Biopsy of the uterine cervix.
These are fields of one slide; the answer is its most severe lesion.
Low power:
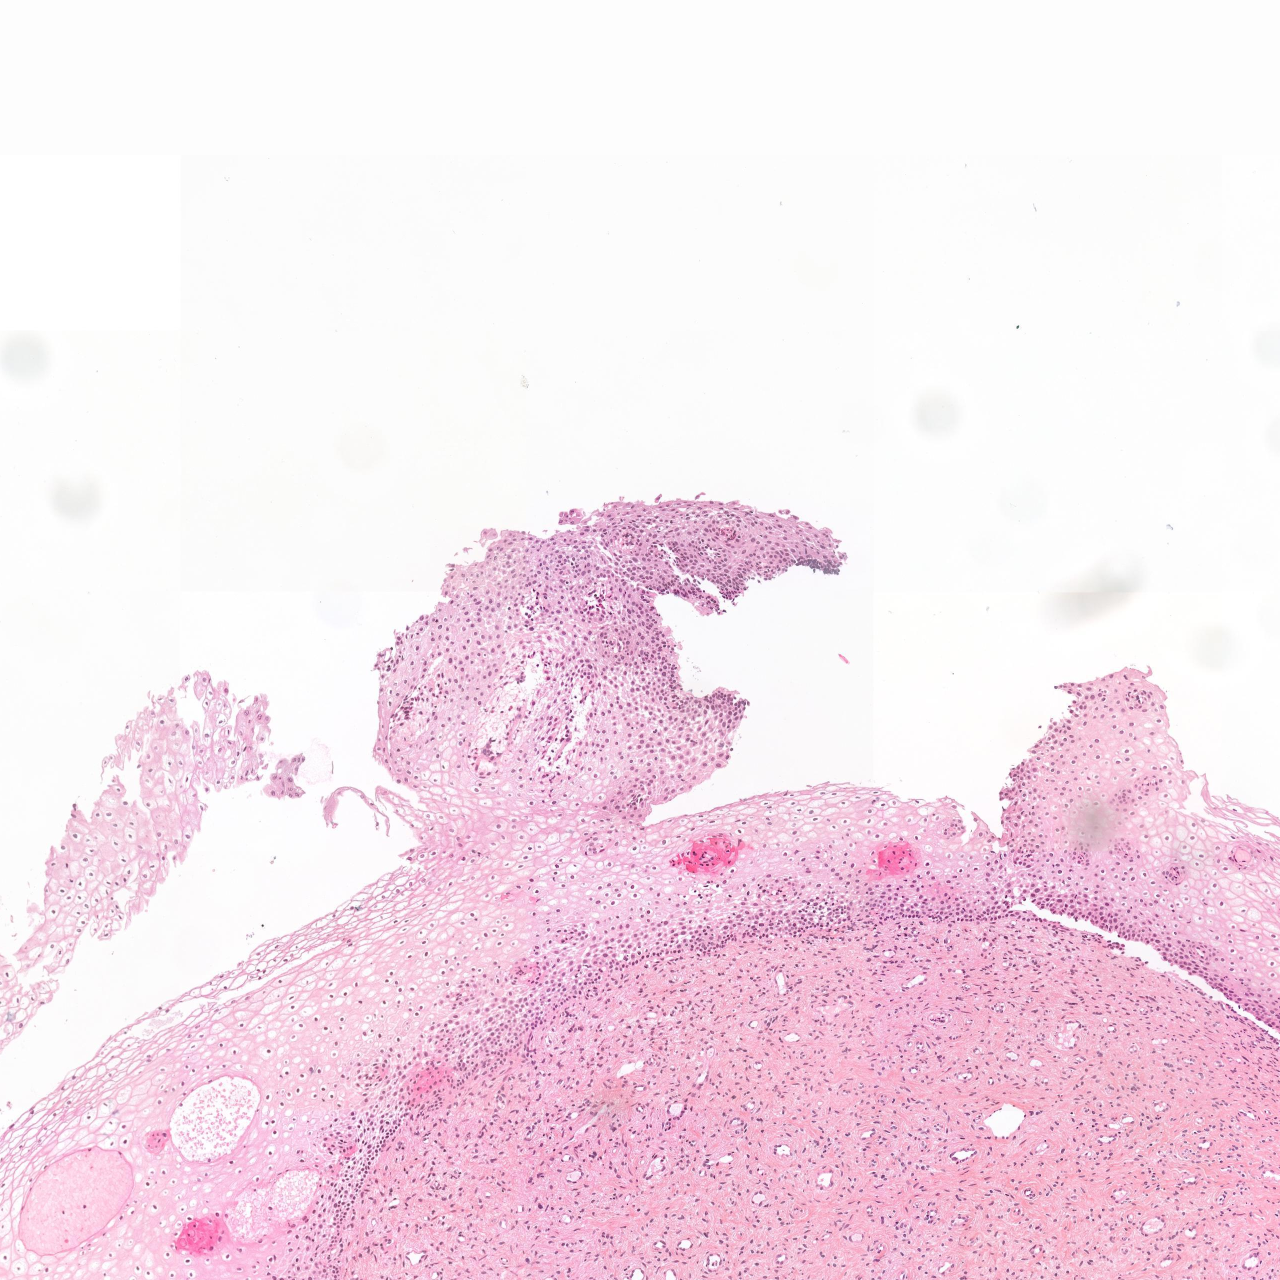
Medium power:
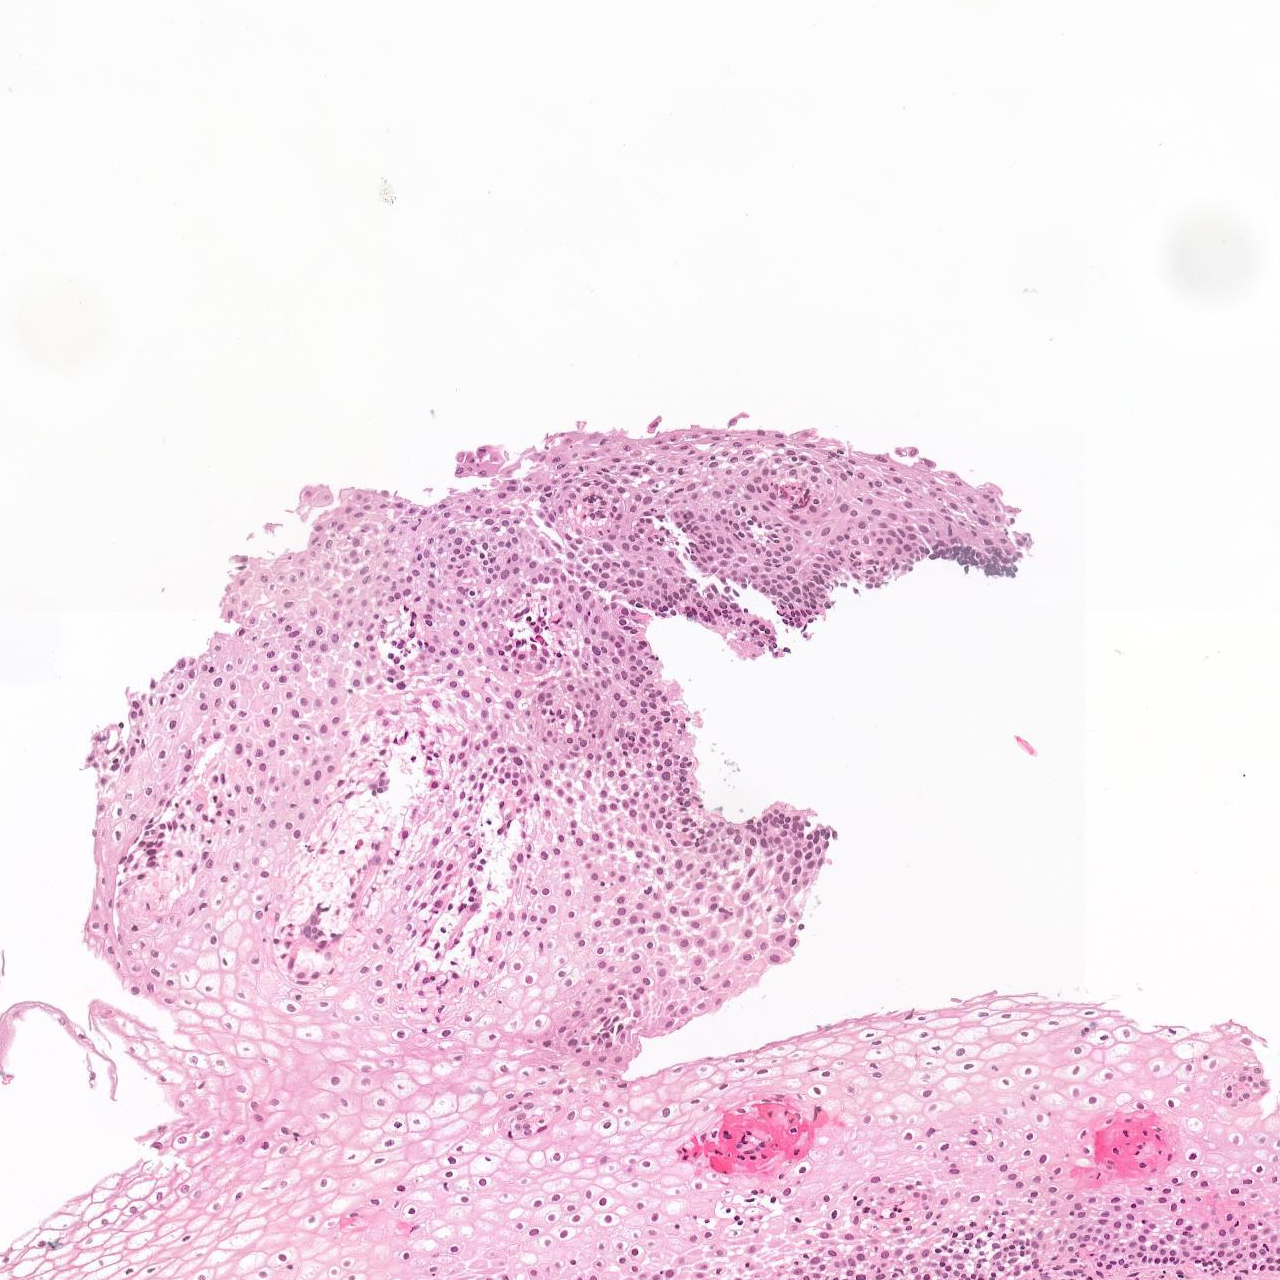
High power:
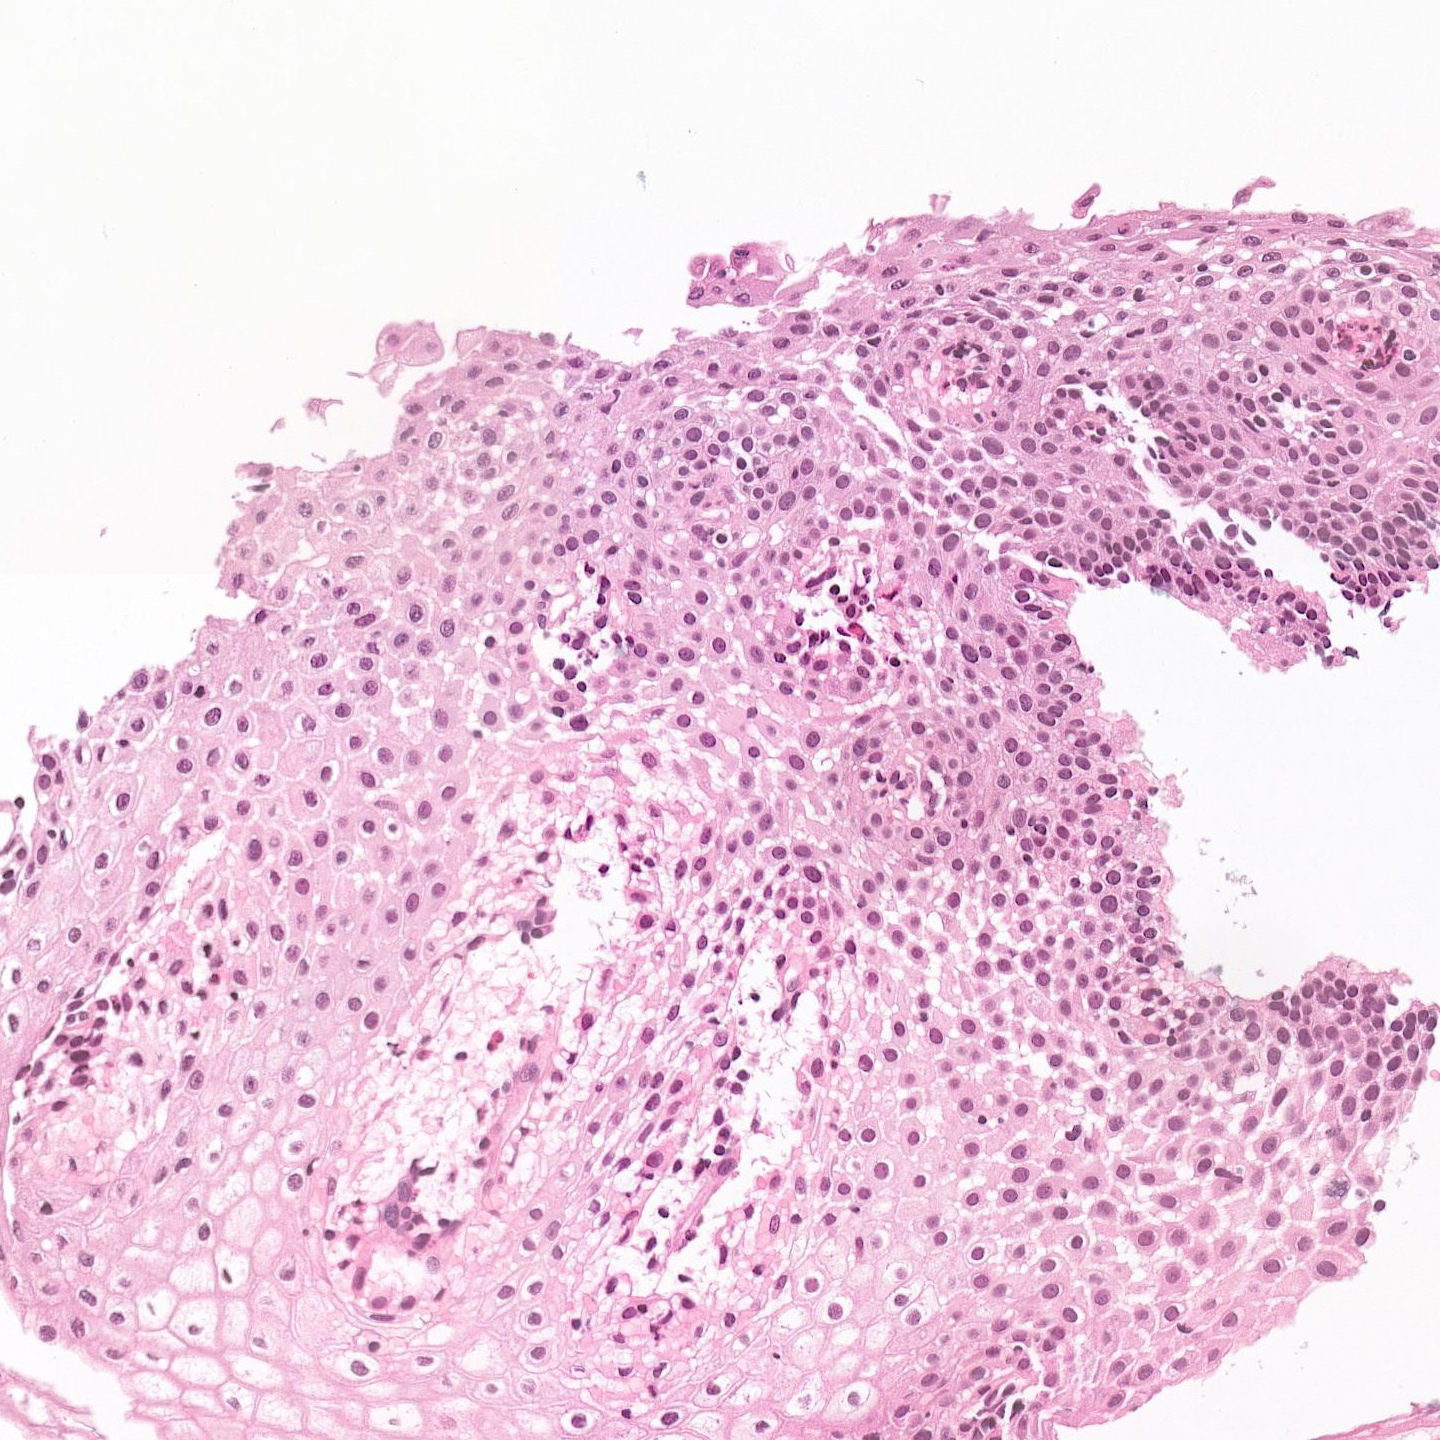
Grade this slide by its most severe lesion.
Slide grade: low-grade squamous intraepithelial lesion.